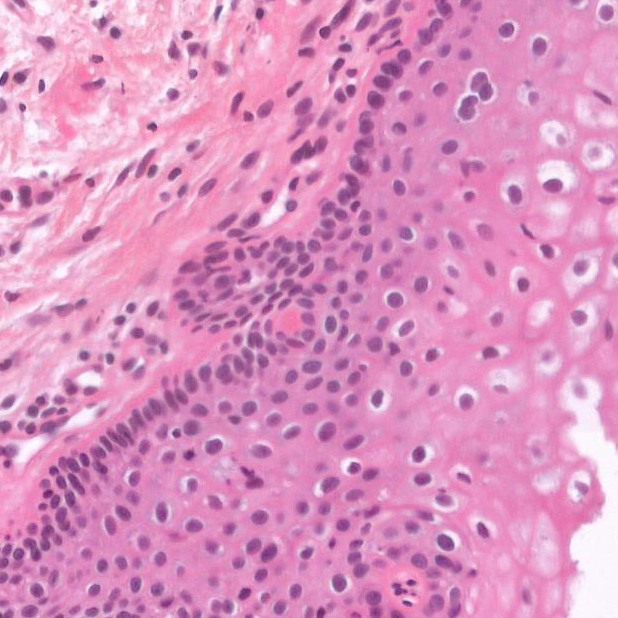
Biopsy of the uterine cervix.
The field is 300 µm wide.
Benign.